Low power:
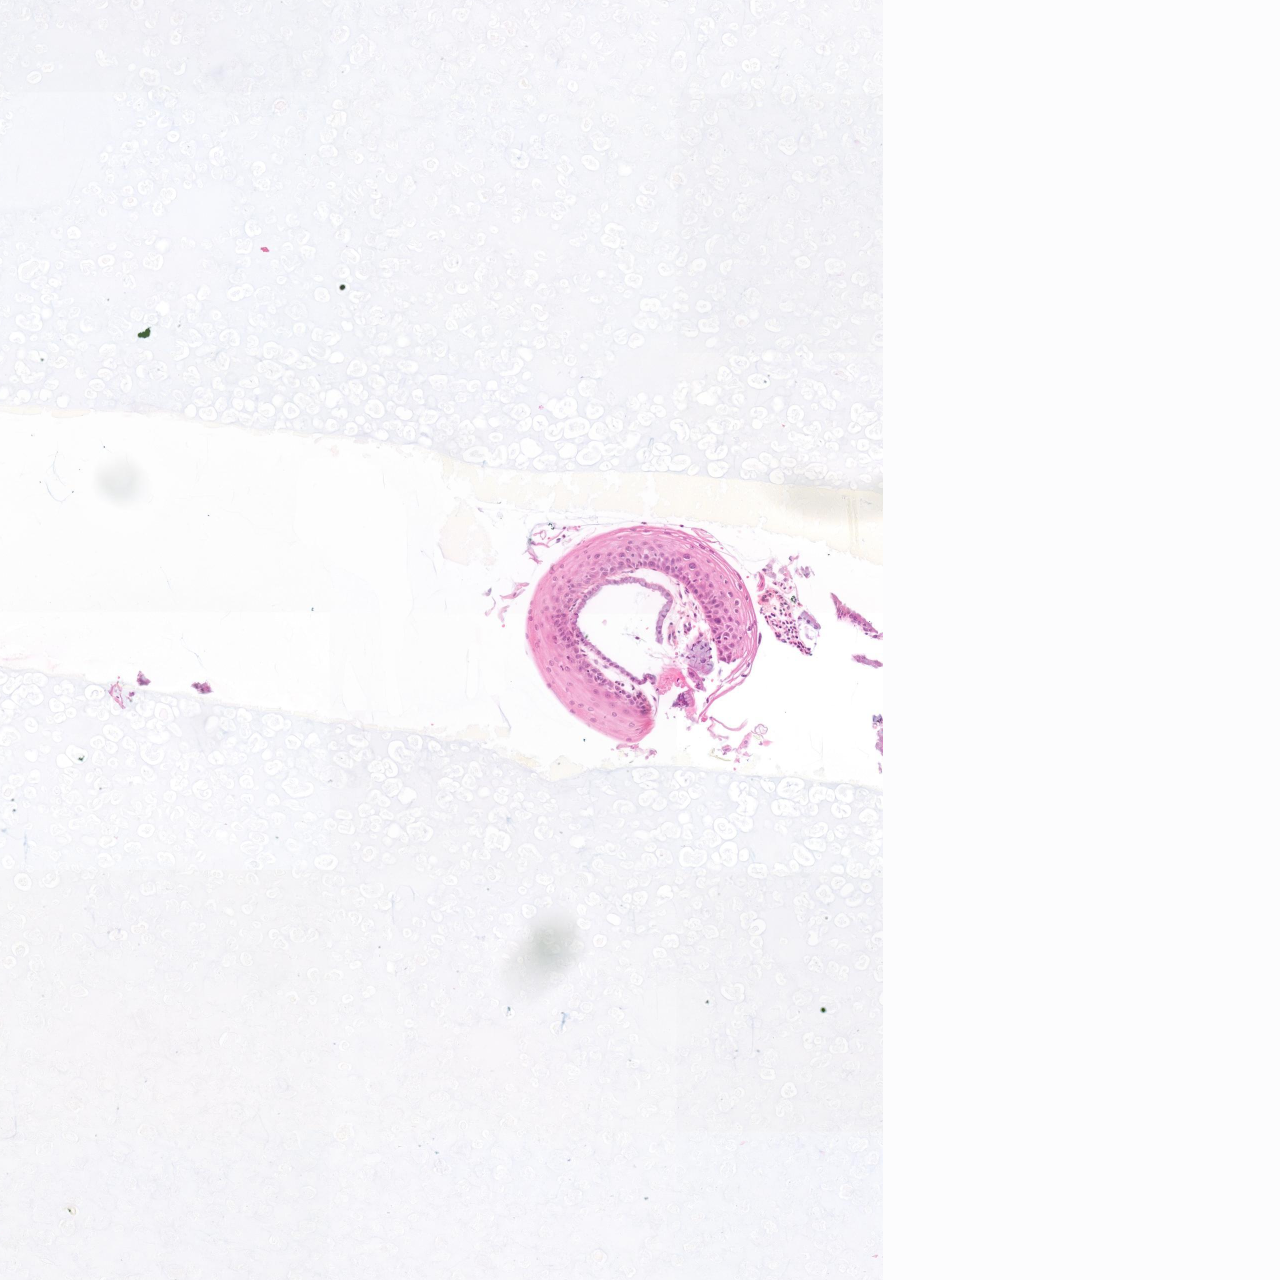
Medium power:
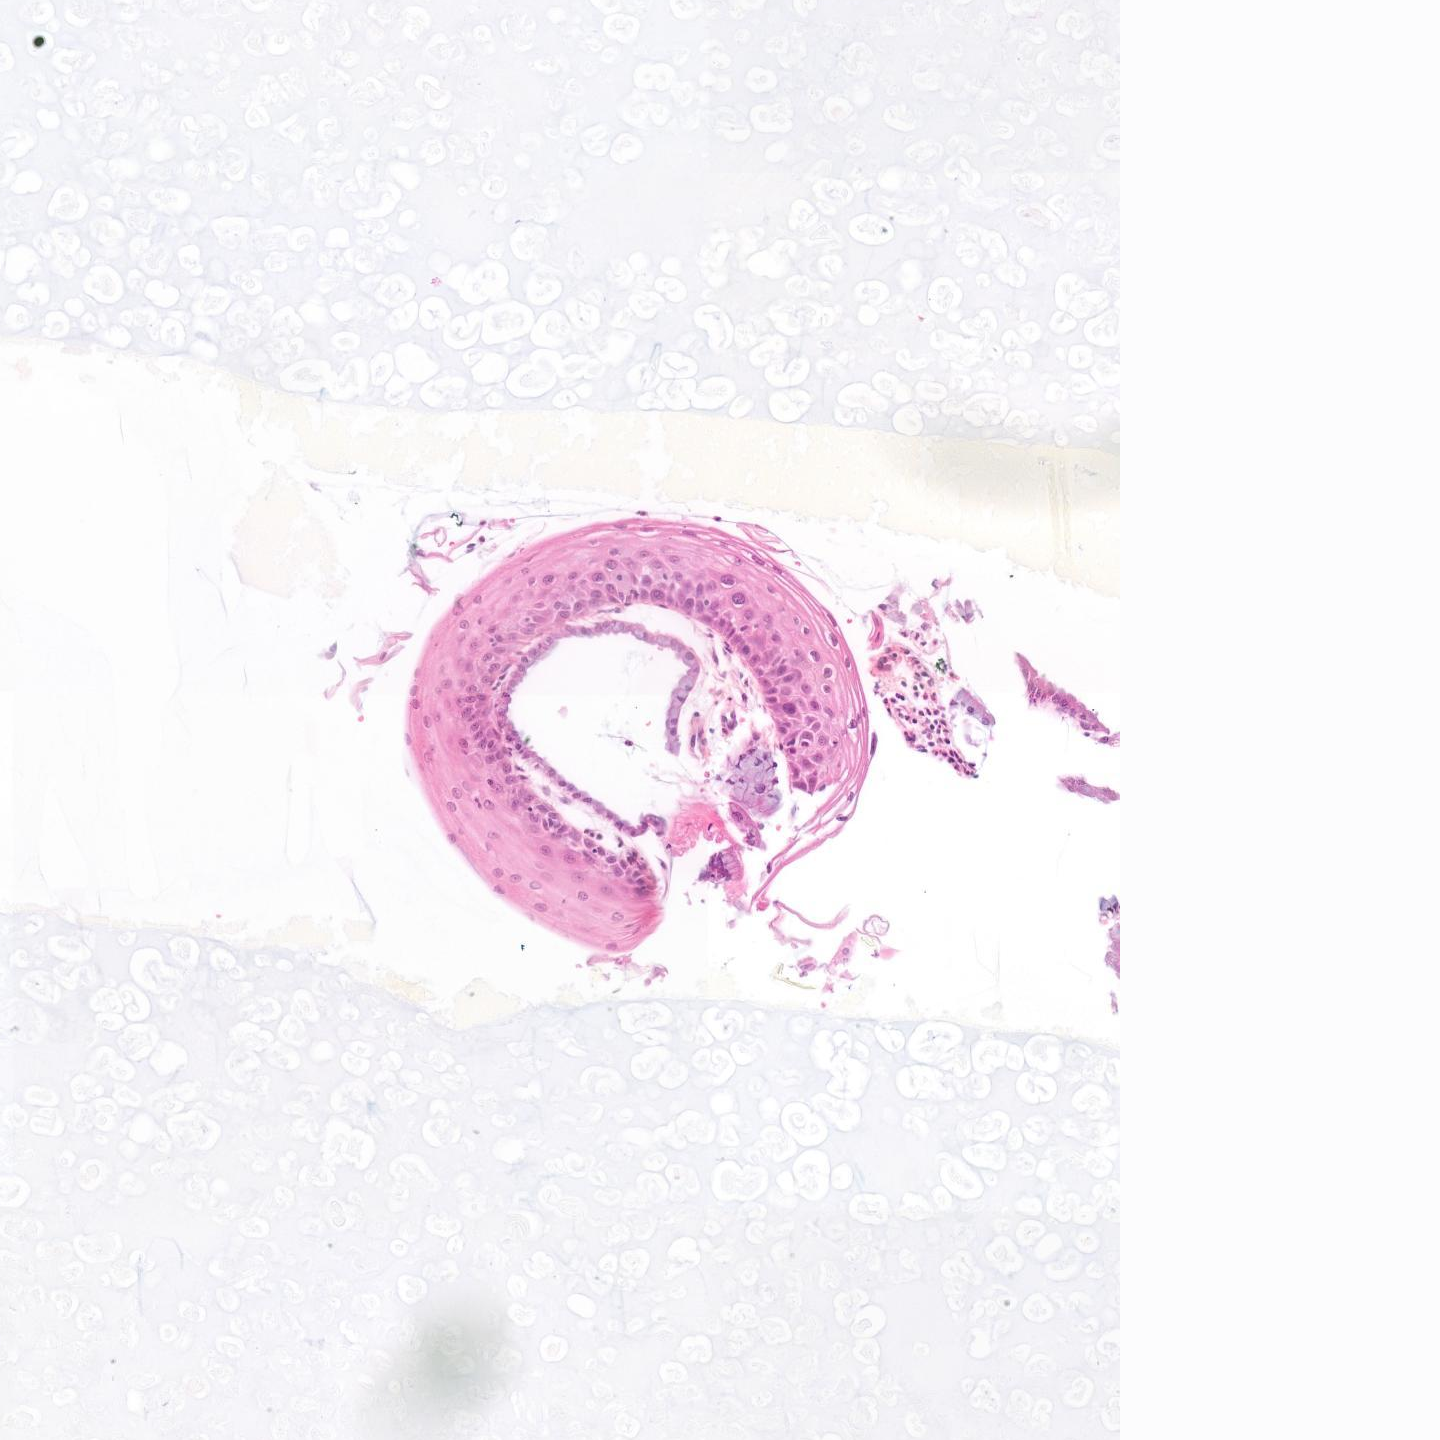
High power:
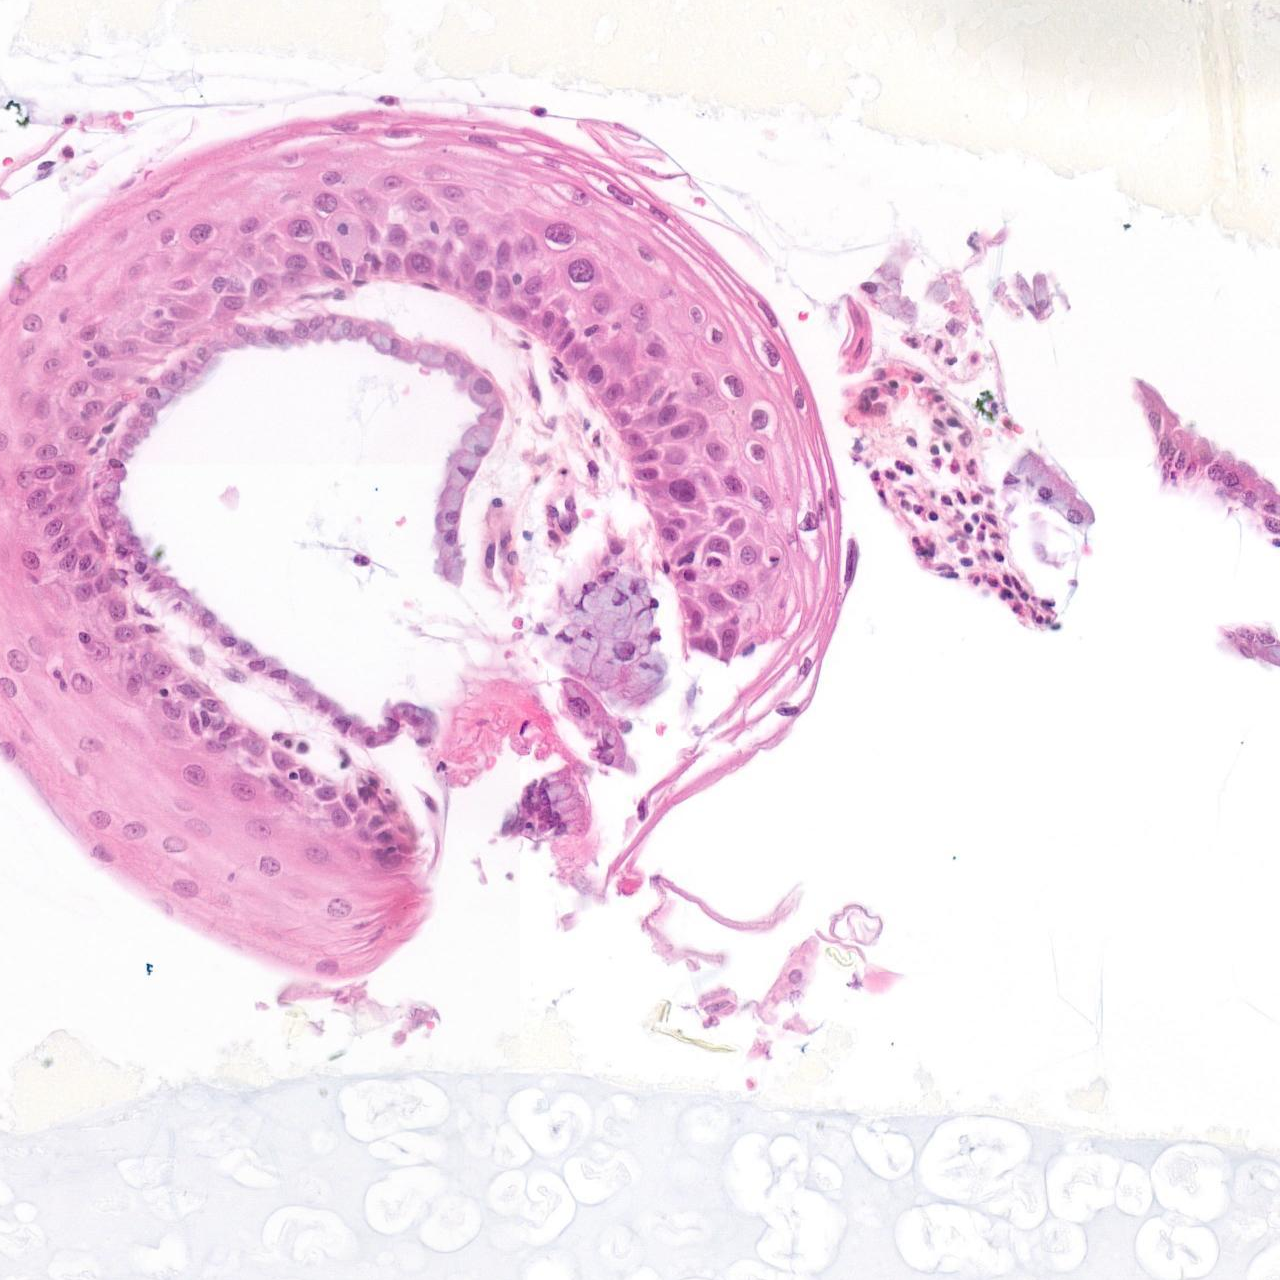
Cervical biopsy.
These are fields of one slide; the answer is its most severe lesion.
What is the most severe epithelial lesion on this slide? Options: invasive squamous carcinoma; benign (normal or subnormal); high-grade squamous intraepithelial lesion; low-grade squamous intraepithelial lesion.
Low-grade squamous intraepithelial lesion.